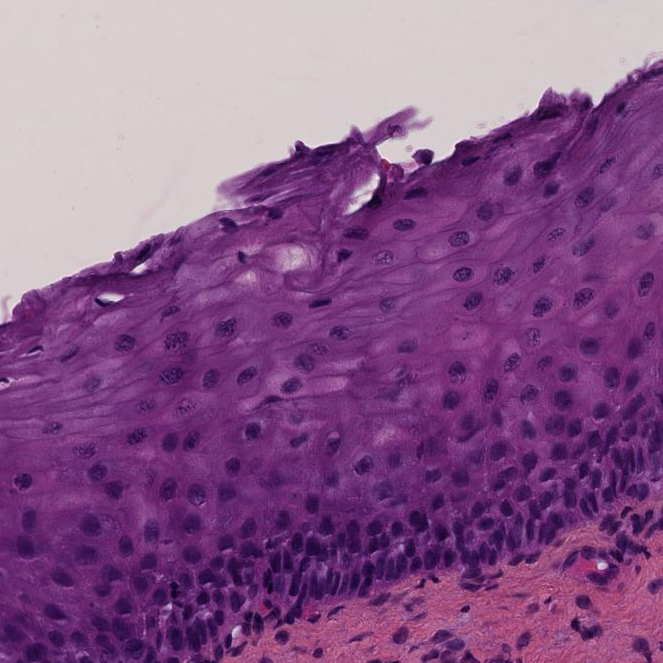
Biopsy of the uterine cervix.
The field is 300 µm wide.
Benign.